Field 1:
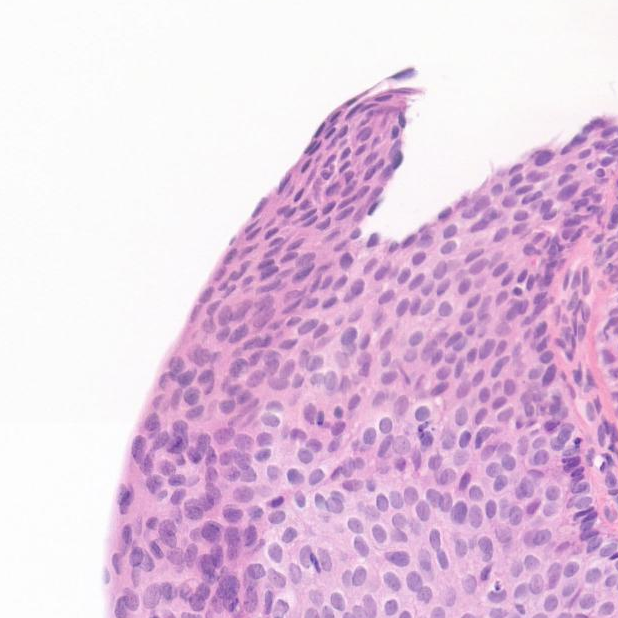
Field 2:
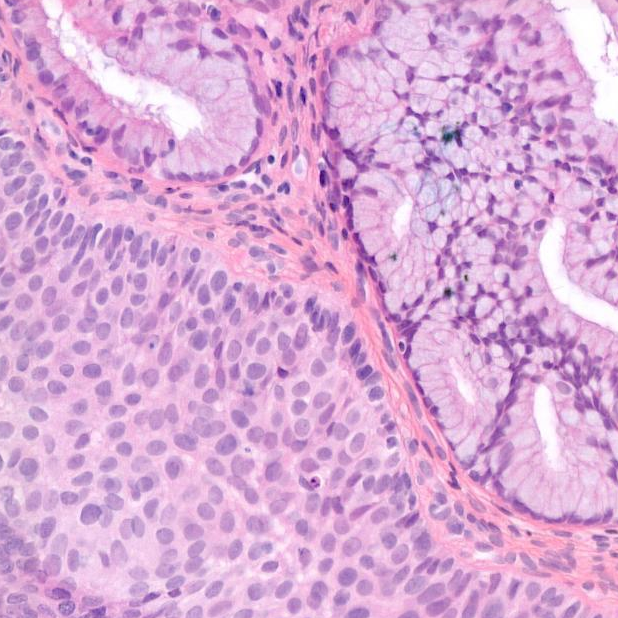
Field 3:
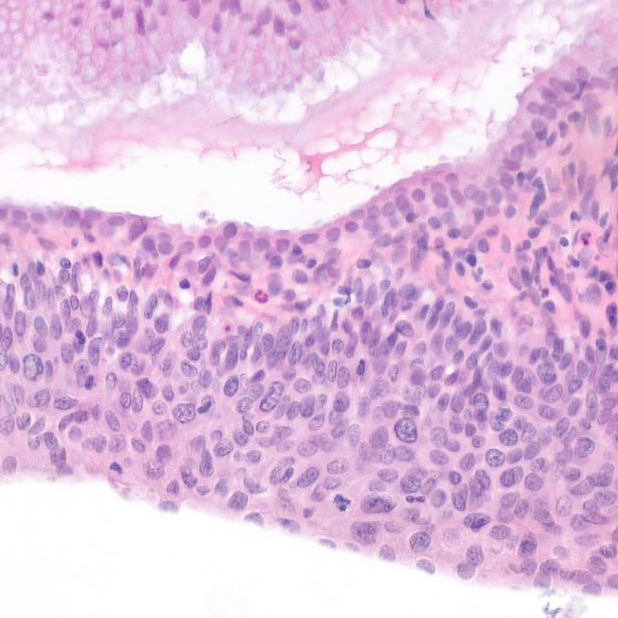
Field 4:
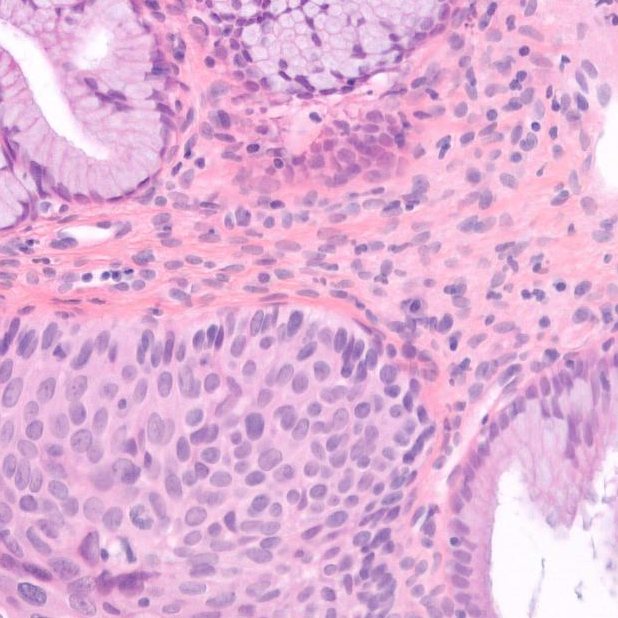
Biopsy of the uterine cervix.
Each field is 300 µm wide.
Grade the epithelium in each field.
Field 1: HSIL (high-grade squamous intraepithelial lesion).
Field 2: HSIL (high-grade squamous intraepithelial lesion).
Field 3: HSIL (high-grade squamous intraepithelial lesion).
Field 4: HSIL (high-grade squamous intraepithelial lesion).